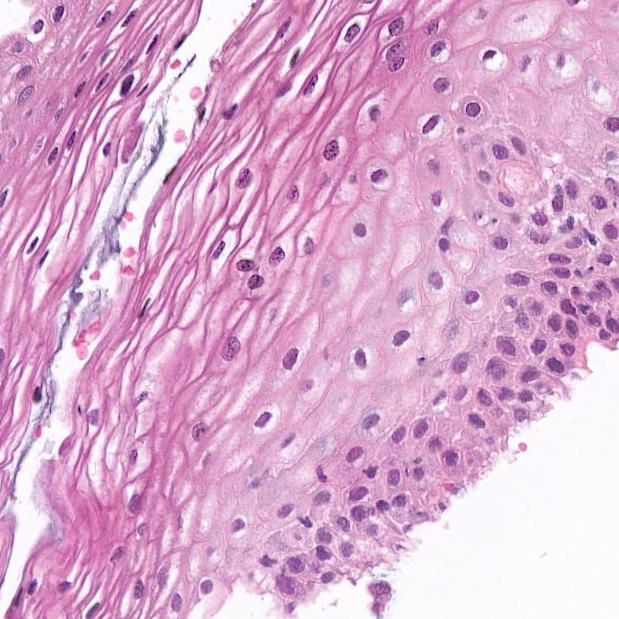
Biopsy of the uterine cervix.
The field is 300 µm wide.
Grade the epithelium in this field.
Benign (normal or subnormal).